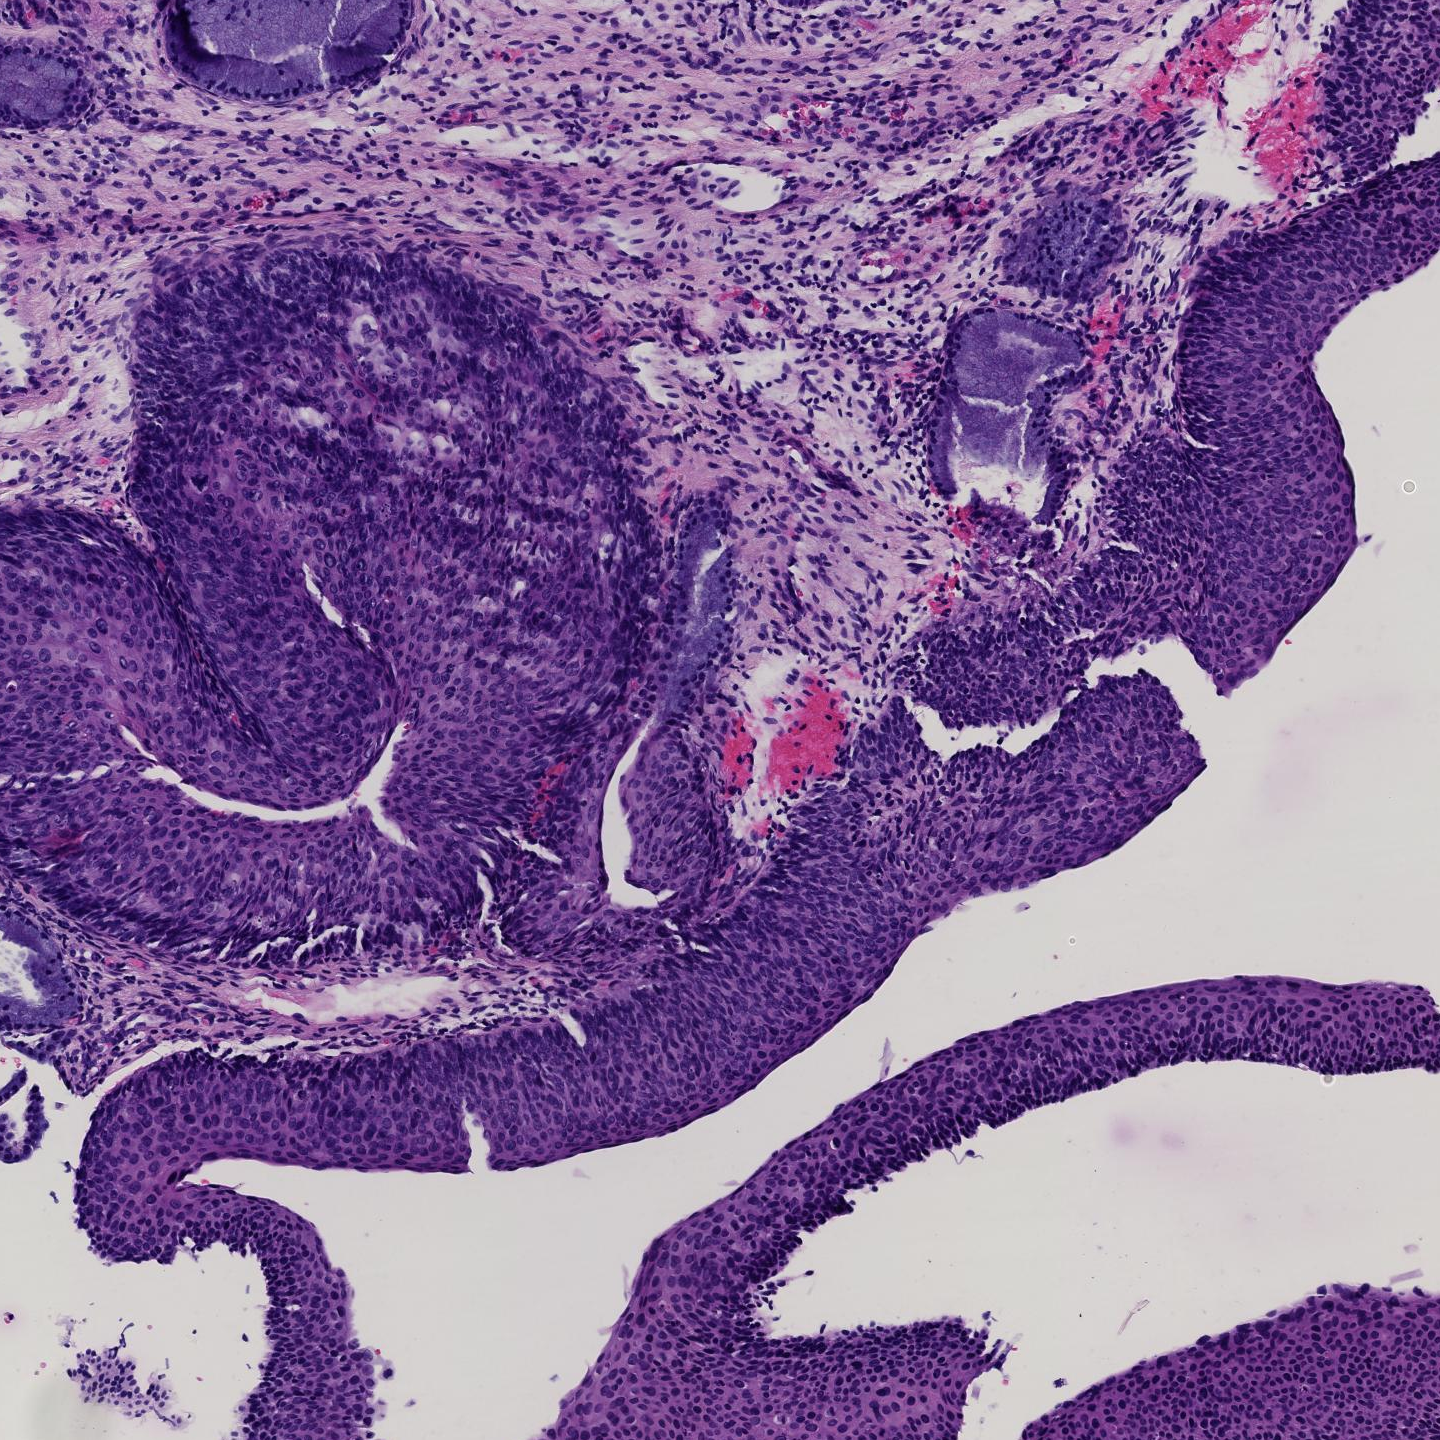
Biopsy of the uterine cervix.
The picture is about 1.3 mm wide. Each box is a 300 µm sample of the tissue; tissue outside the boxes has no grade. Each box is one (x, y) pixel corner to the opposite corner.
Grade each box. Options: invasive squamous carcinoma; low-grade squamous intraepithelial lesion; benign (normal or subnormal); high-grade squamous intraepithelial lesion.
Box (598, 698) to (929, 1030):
High-grade squamous intraepithelial lesion.
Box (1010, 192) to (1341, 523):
High-grade squamous intraepithelial lesion.